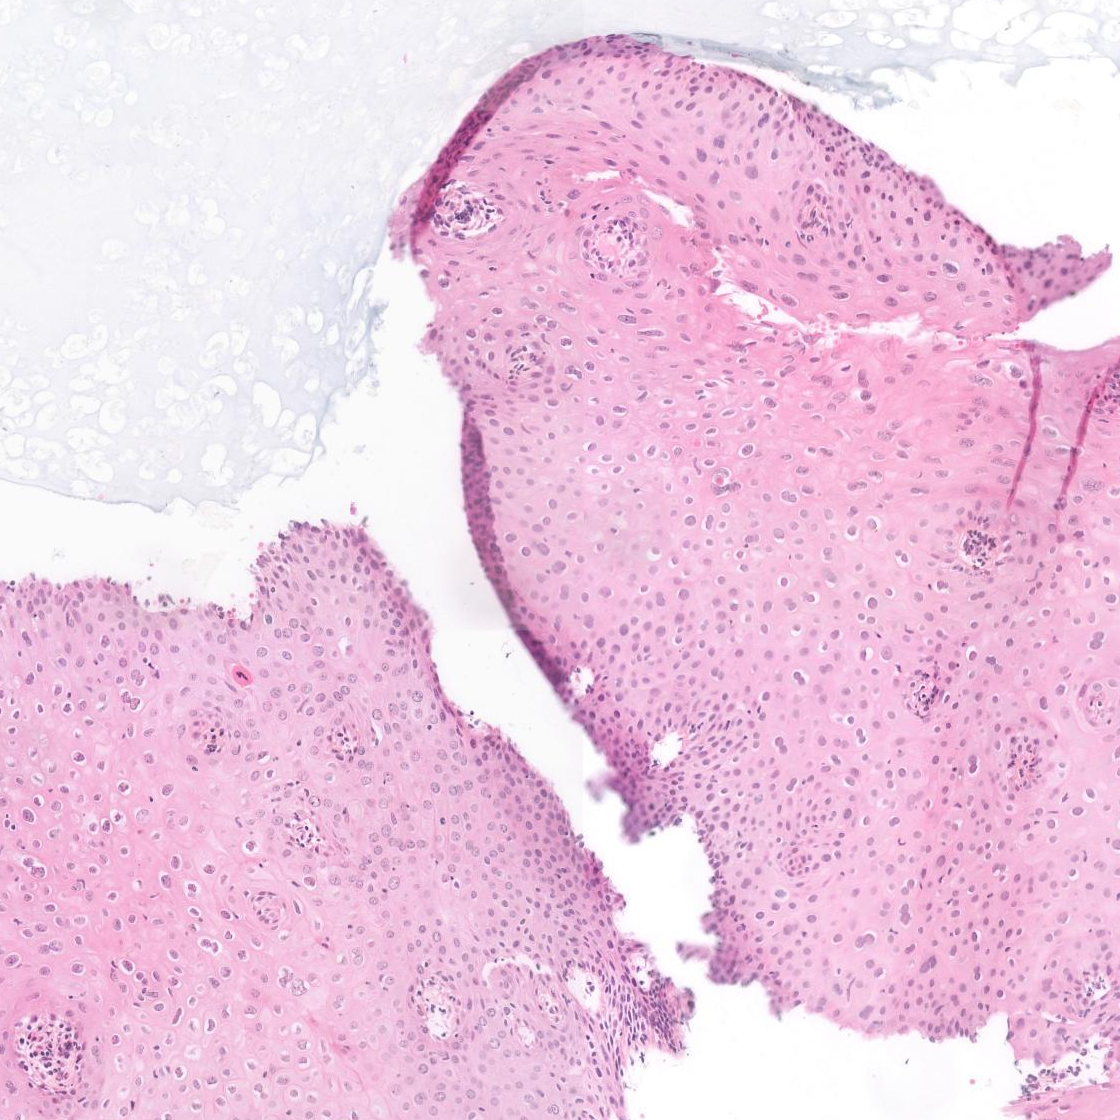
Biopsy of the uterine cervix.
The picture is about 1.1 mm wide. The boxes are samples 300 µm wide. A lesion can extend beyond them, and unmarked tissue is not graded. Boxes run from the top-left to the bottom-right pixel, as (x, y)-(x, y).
Low-grade squamous intraepithelial lesion: (741, 18)-(1050, 328); (49, 582)-(359, 891); (556, 689)-(866, 999)